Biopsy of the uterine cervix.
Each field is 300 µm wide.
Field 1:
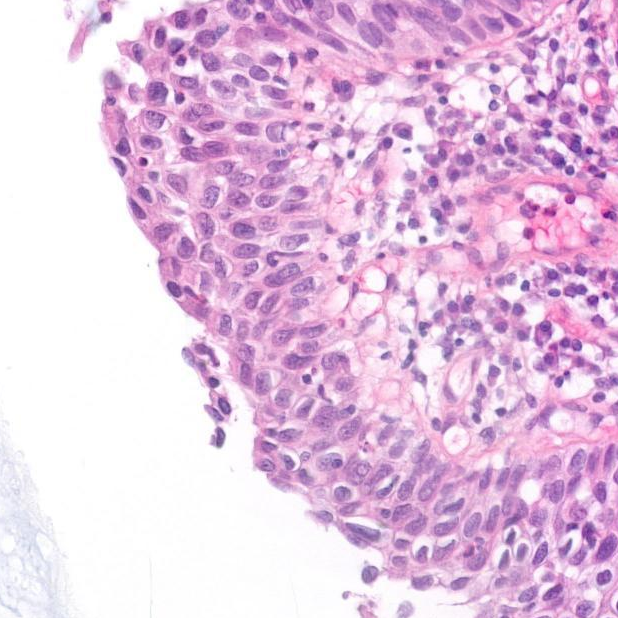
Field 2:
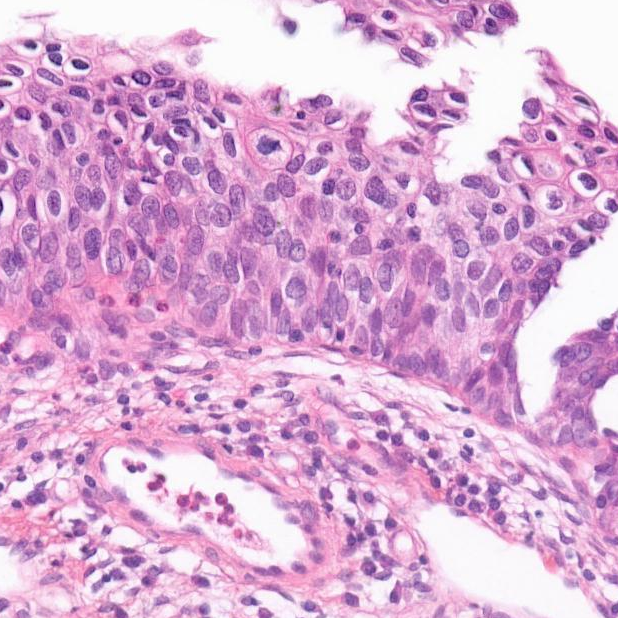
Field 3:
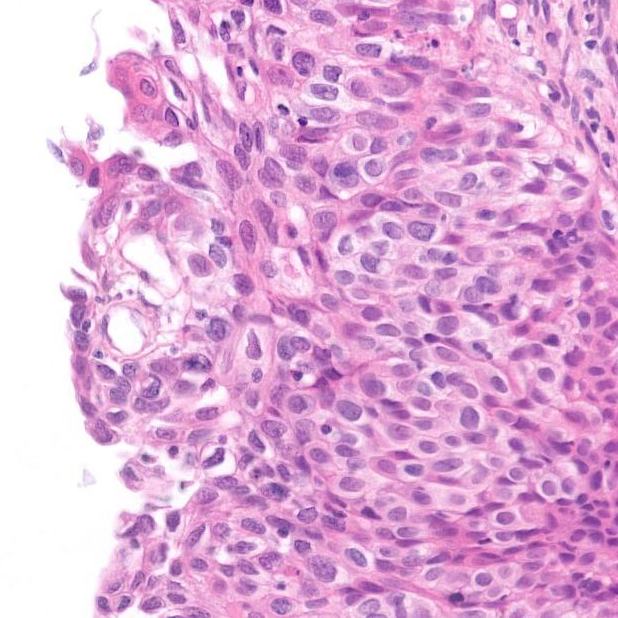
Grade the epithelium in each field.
Field 1: high-grade squamous intraepithelial lesion.
Field 2: high-grade squamous intraepithelial lesion.
Field 3: high-grade squamous intraepithelial lesion.